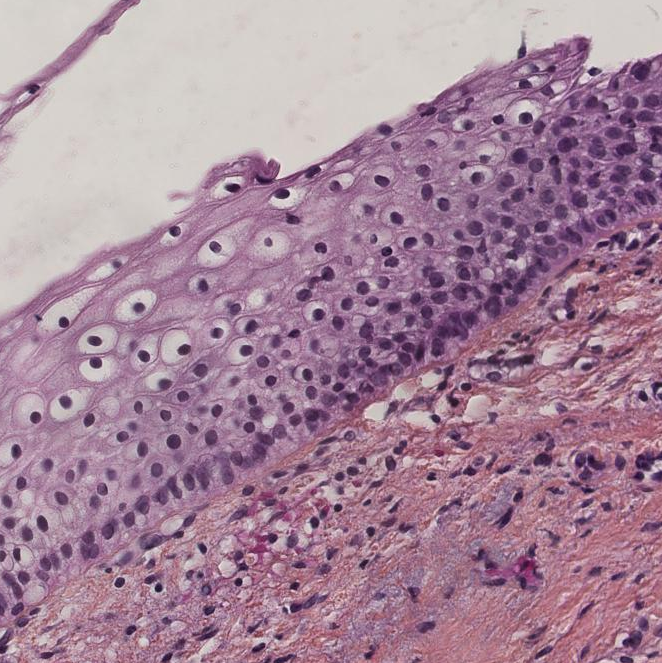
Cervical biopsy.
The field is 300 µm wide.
Benign (normal or subnormal).